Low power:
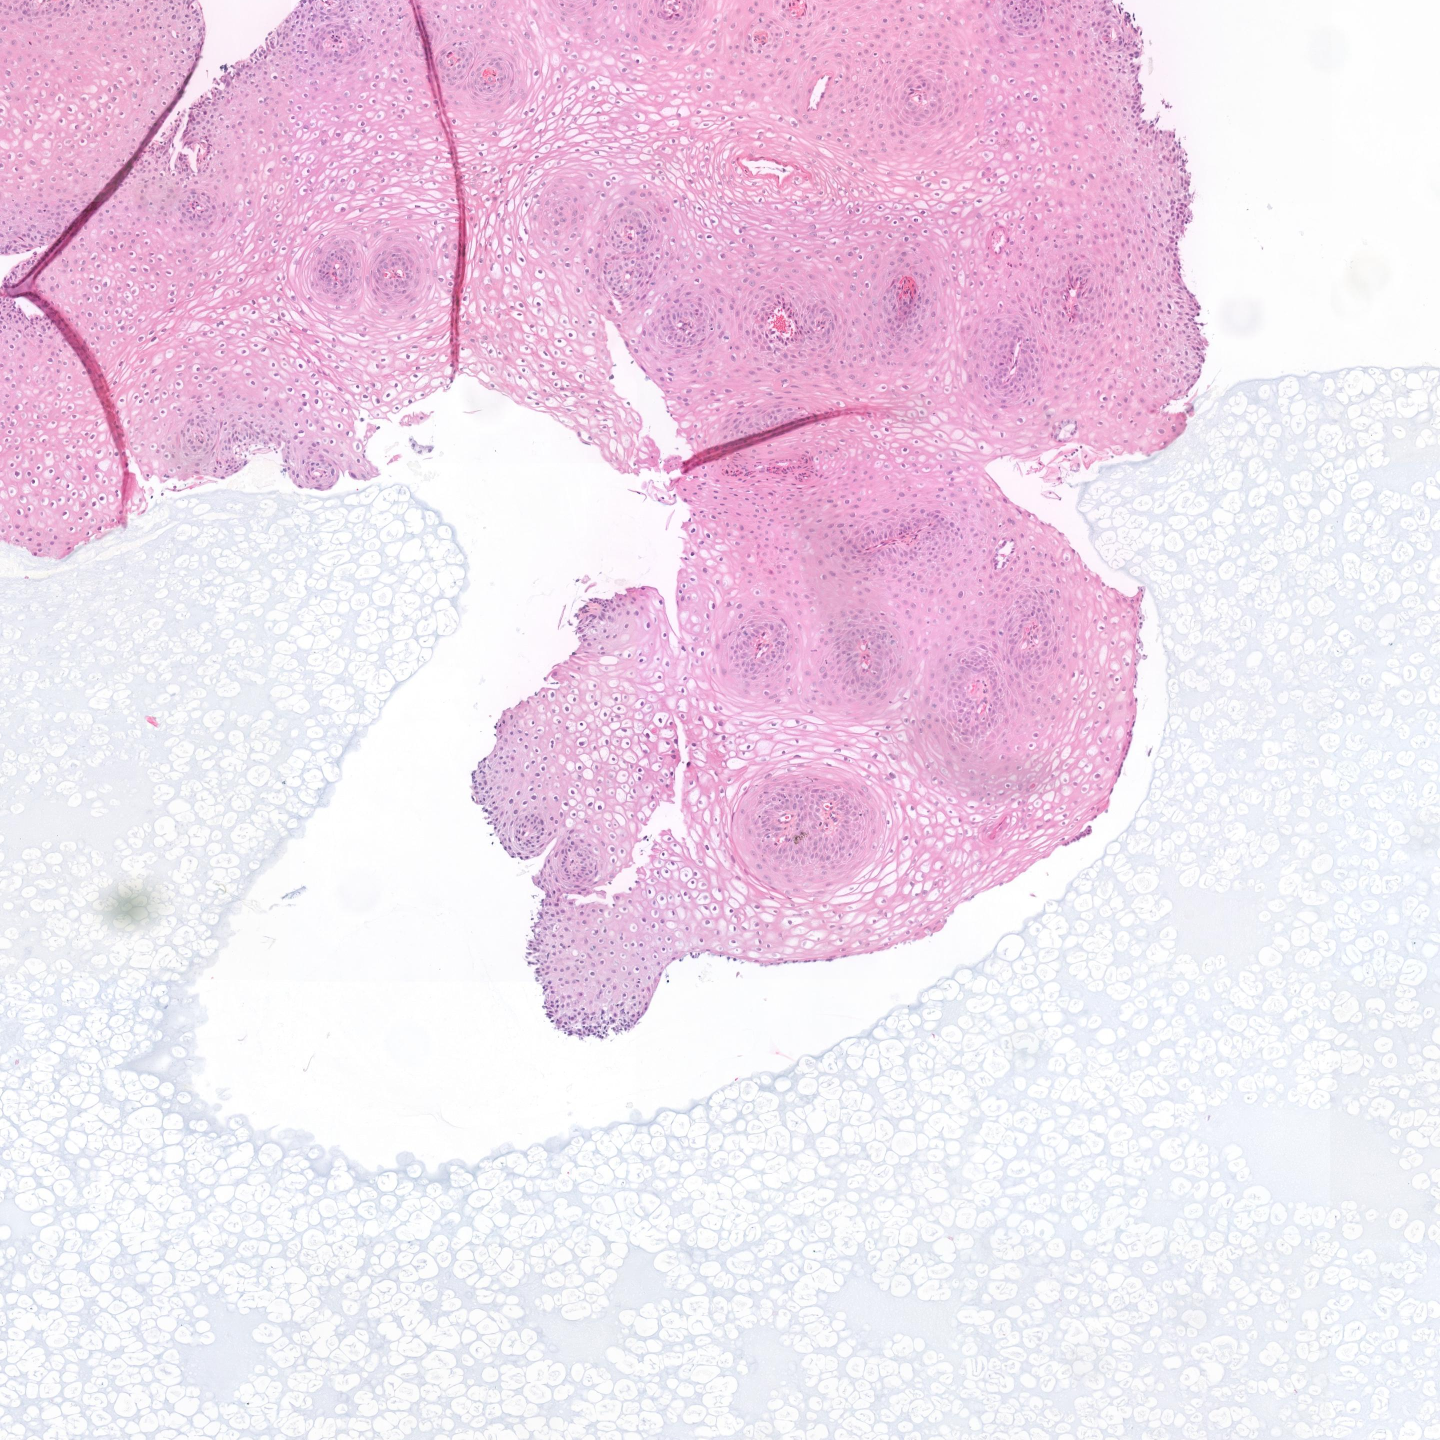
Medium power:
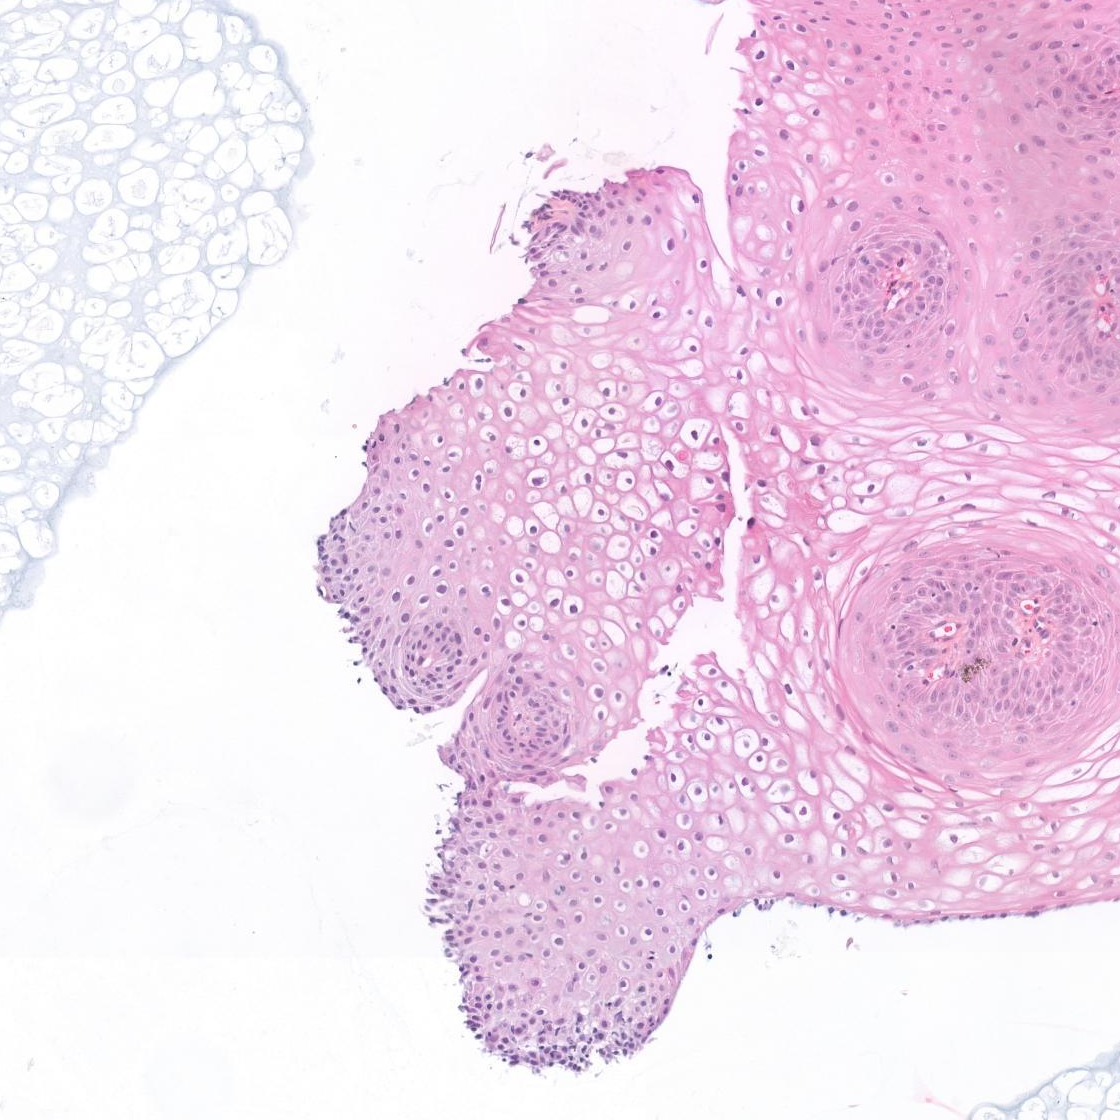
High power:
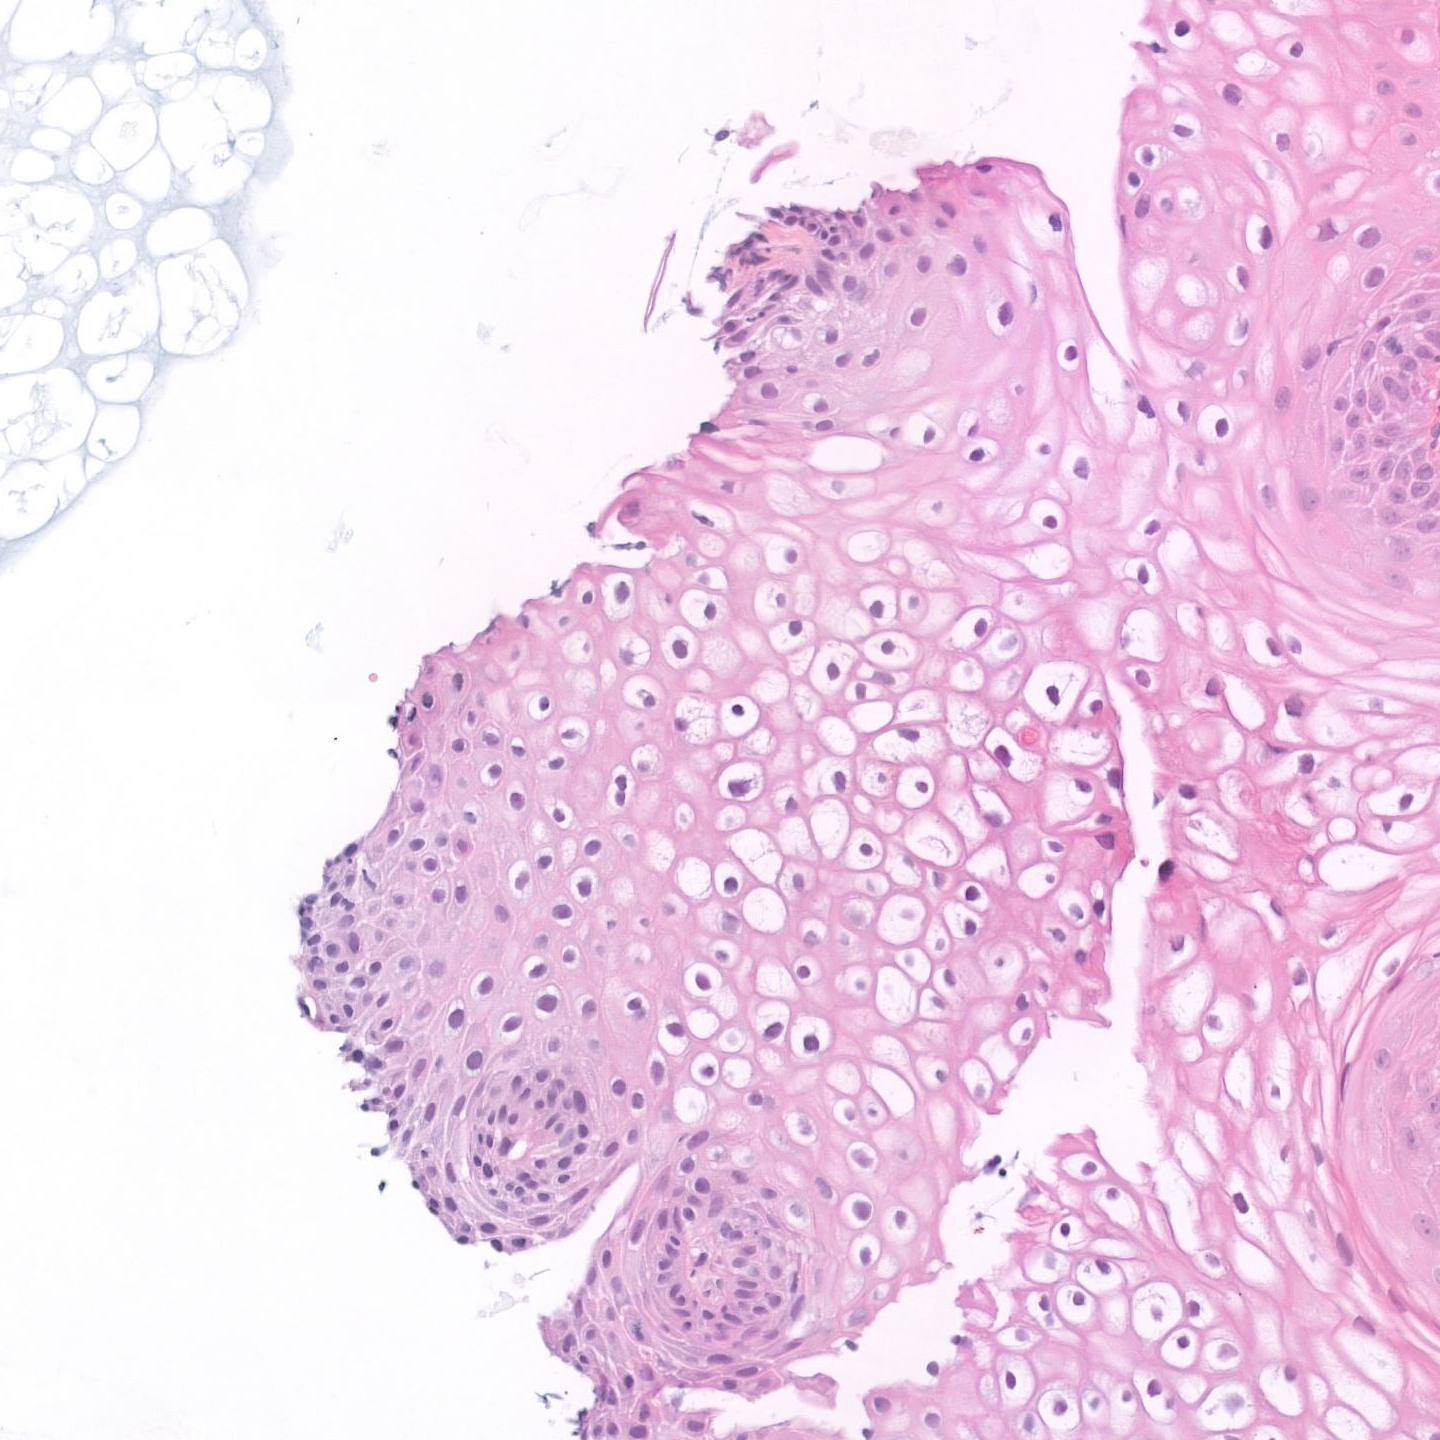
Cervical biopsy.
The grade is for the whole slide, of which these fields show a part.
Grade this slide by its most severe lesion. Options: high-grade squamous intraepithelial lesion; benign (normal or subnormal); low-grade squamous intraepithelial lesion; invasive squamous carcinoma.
Low-grade squamous intraepithelial lesion.